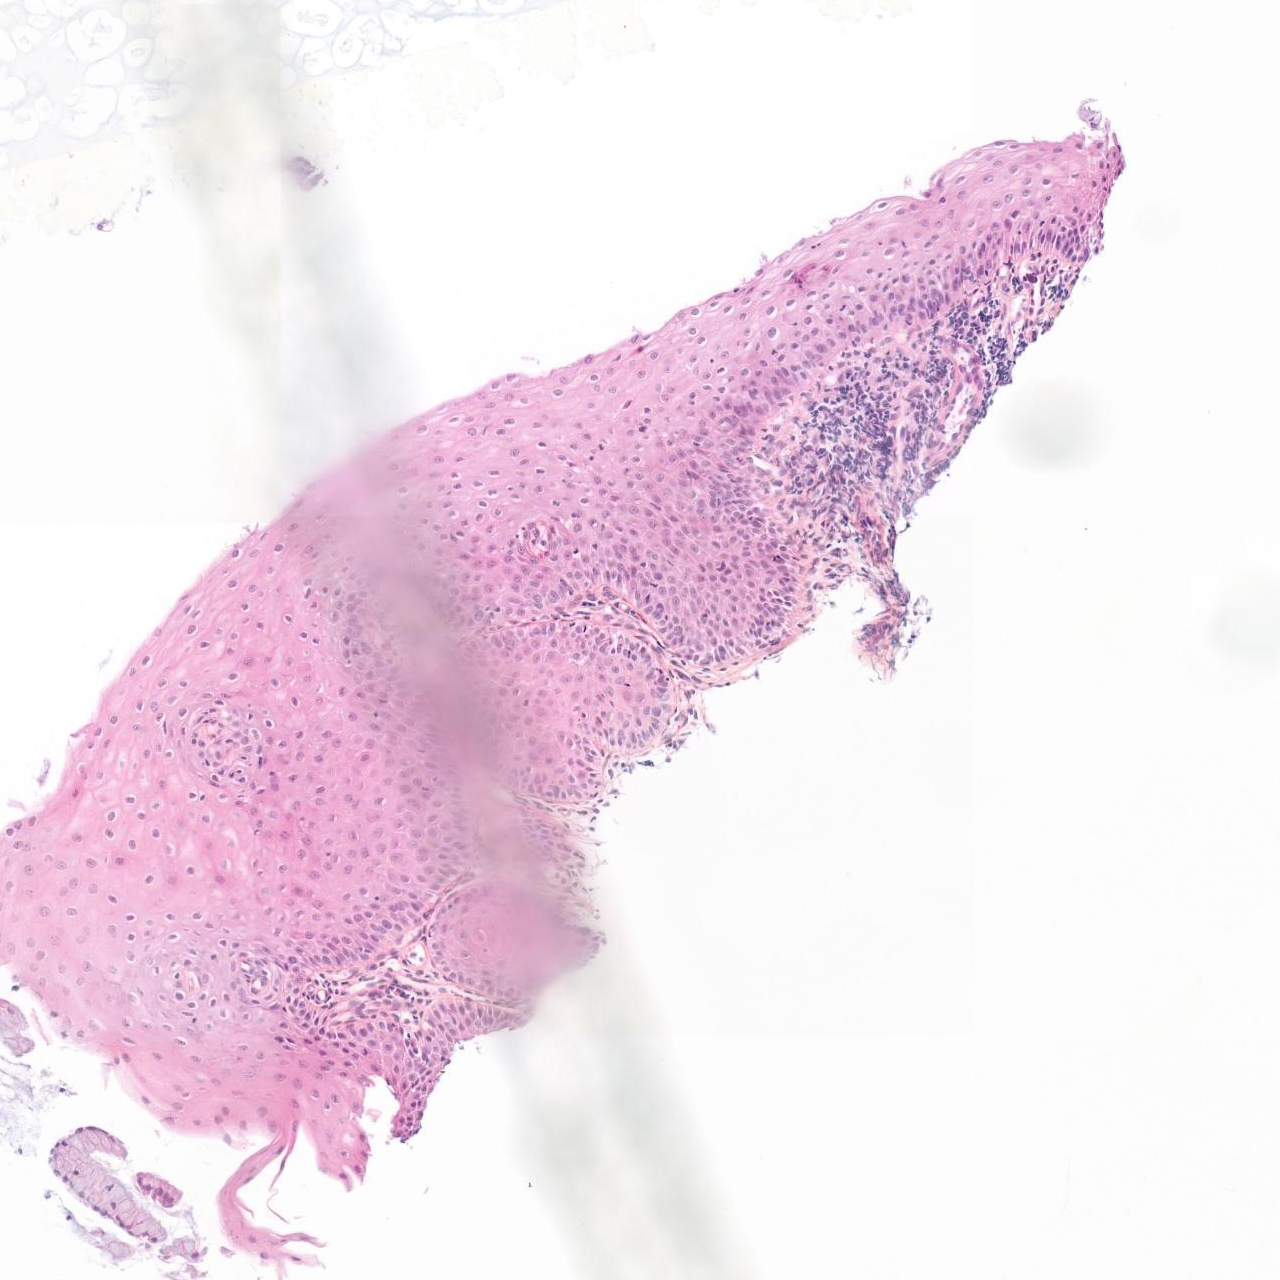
Cervical biopsy.
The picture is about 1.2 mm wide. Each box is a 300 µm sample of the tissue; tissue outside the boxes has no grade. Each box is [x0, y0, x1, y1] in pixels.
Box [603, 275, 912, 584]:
Benign.
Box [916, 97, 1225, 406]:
Benign.
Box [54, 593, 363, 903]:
Benign.
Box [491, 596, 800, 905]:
Benign.